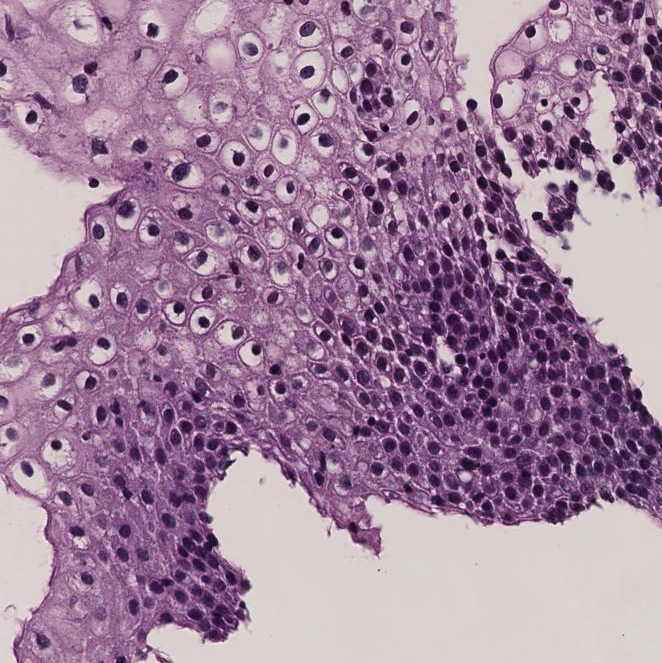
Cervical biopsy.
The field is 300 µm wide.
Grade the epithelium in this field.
Benign (normal or subnormal).